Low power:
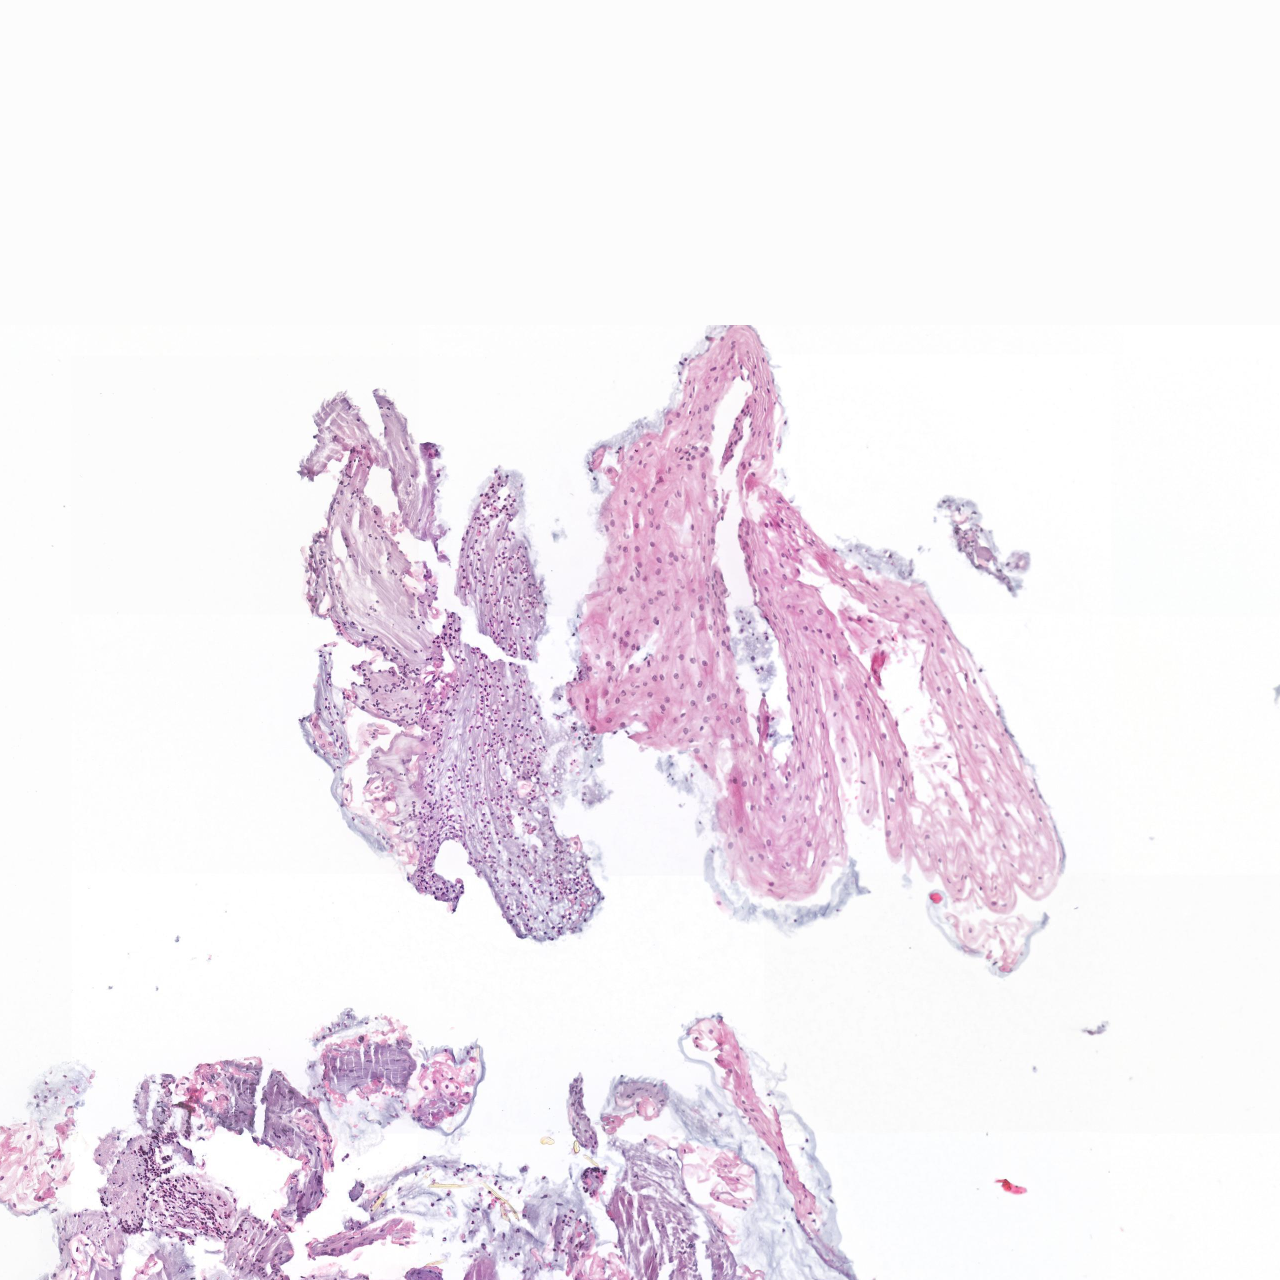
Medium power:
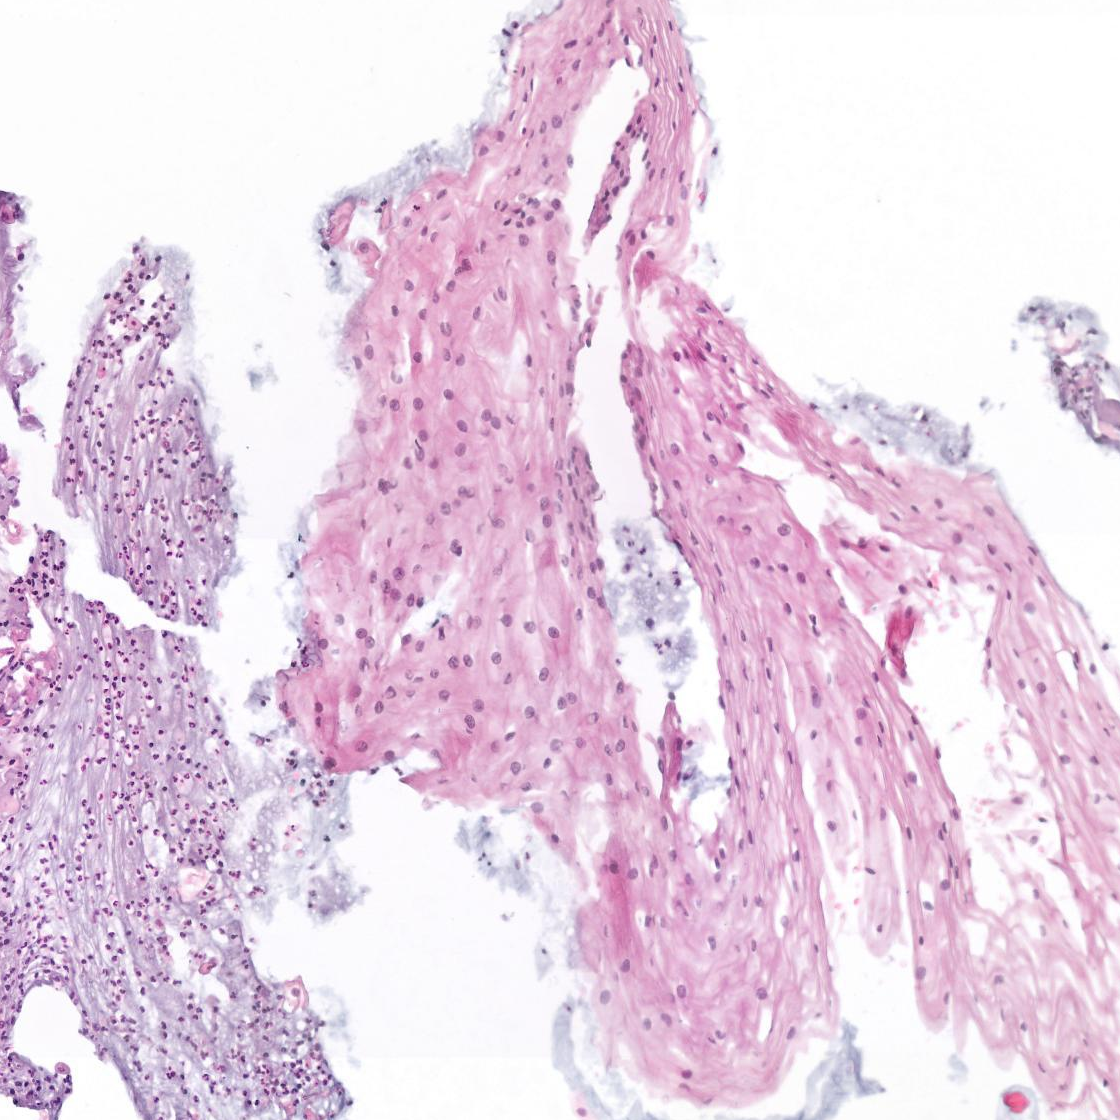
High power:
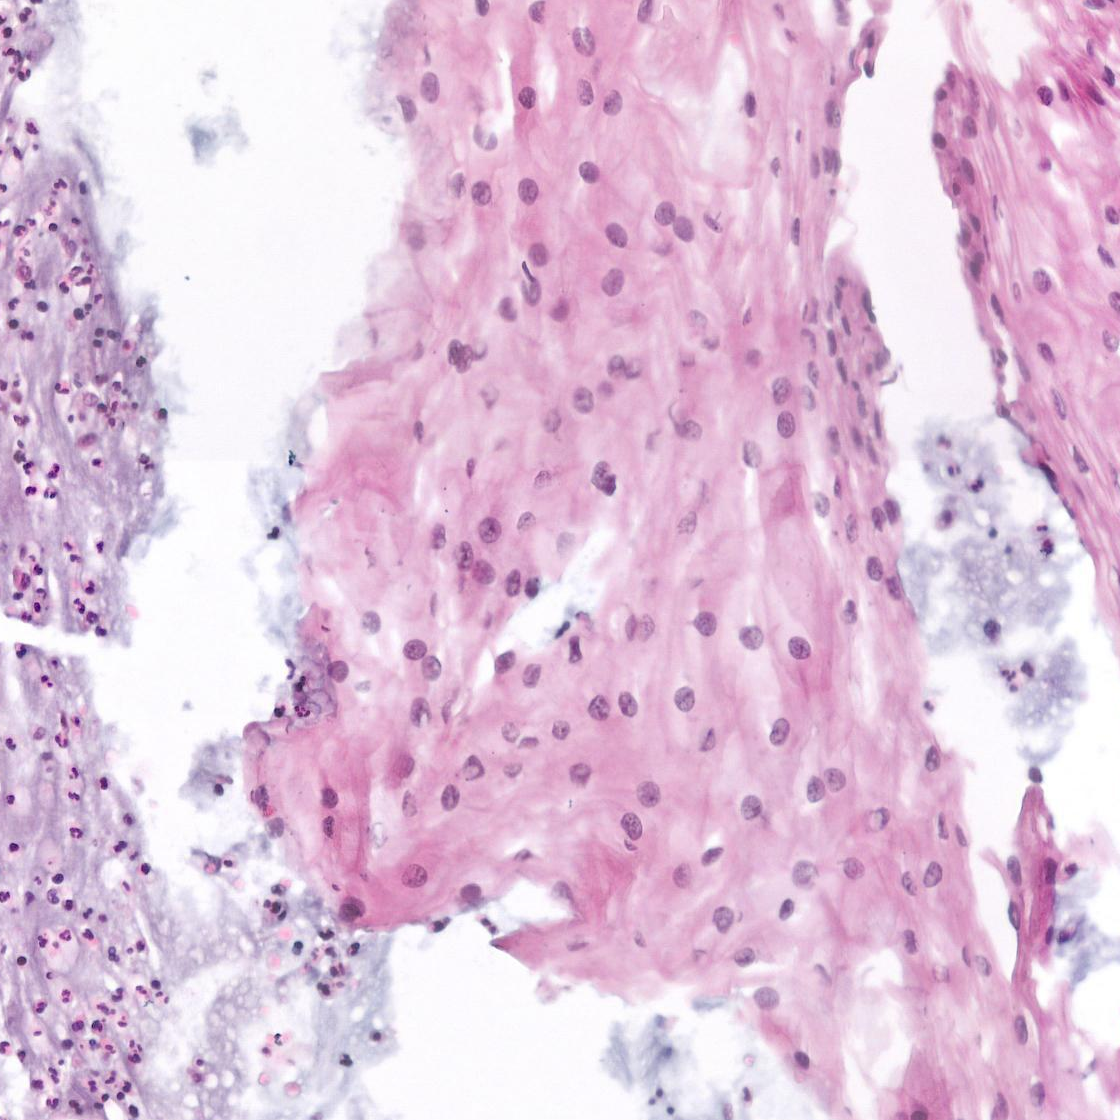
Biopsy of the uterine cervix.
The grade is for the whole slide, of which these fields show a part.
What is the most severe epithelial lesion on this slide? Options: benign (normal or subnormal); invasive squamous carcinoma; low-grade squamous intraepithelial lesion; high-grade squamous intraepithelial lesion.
Benign (normal or subnormal).